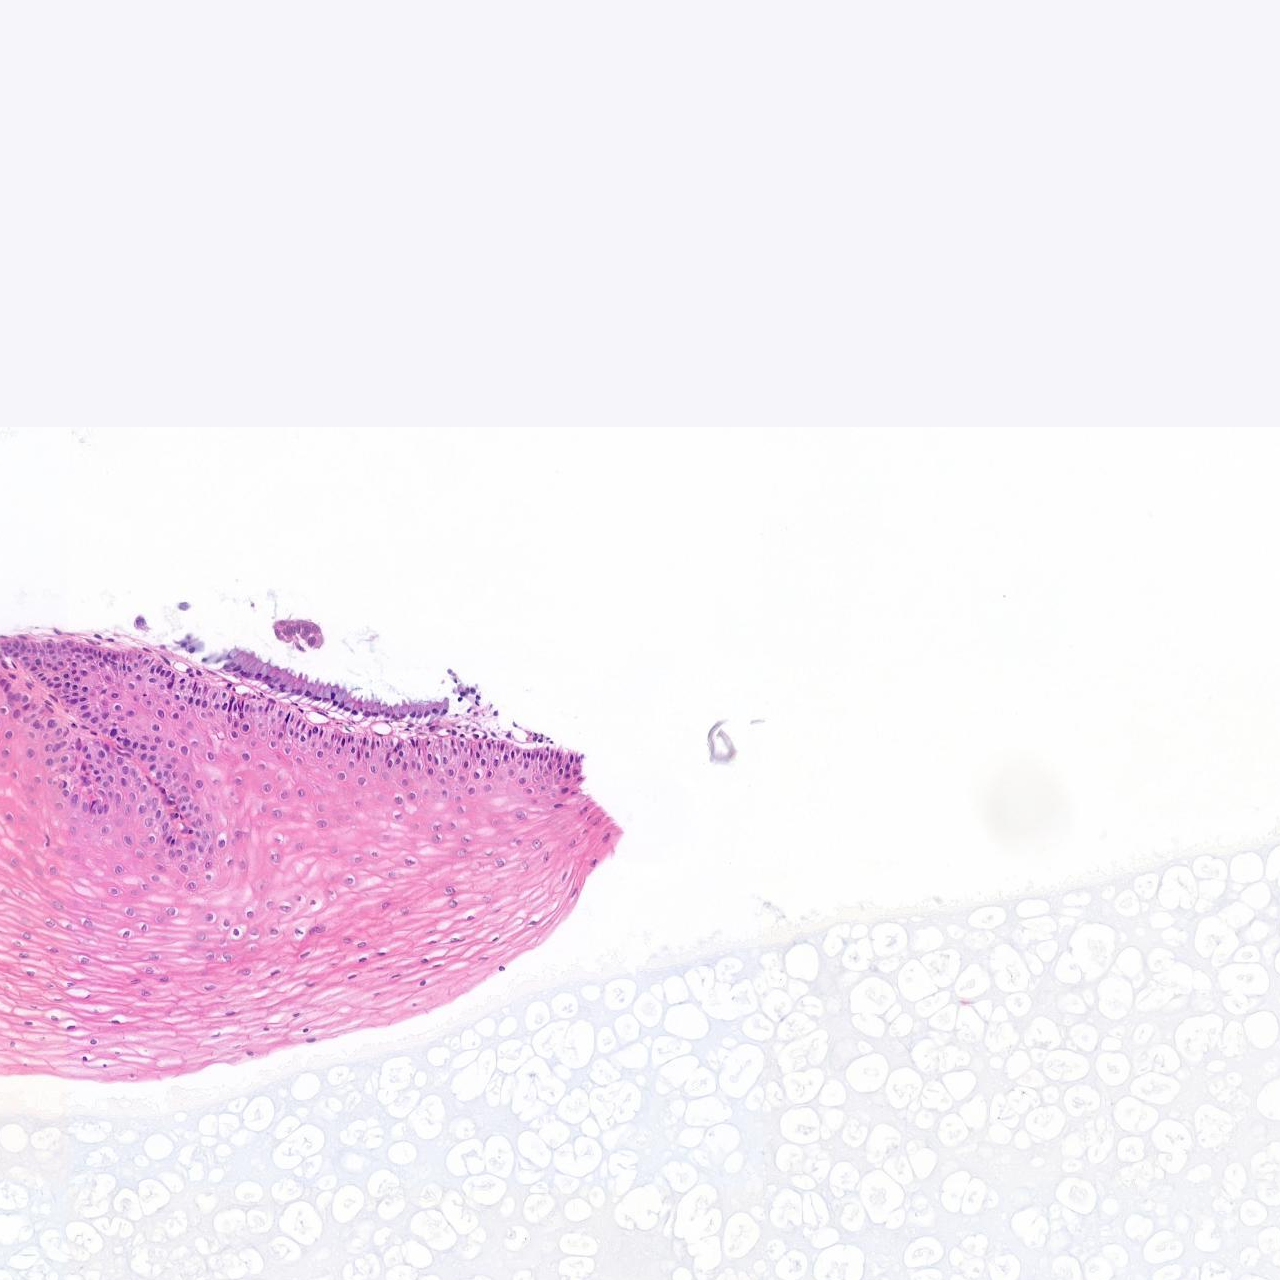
Cervical biopsy.
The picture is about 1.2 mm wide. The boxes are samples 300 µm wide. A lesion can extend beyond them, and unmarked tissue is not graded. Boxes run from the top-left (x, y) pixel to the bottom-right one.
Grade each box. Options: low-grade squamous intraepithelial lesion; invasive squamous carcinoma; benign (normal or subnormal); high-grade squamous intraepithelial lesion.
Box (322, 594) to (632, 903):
Benign (normal or subnormal).
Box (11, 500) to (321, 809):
Benign (normal or subnormal).